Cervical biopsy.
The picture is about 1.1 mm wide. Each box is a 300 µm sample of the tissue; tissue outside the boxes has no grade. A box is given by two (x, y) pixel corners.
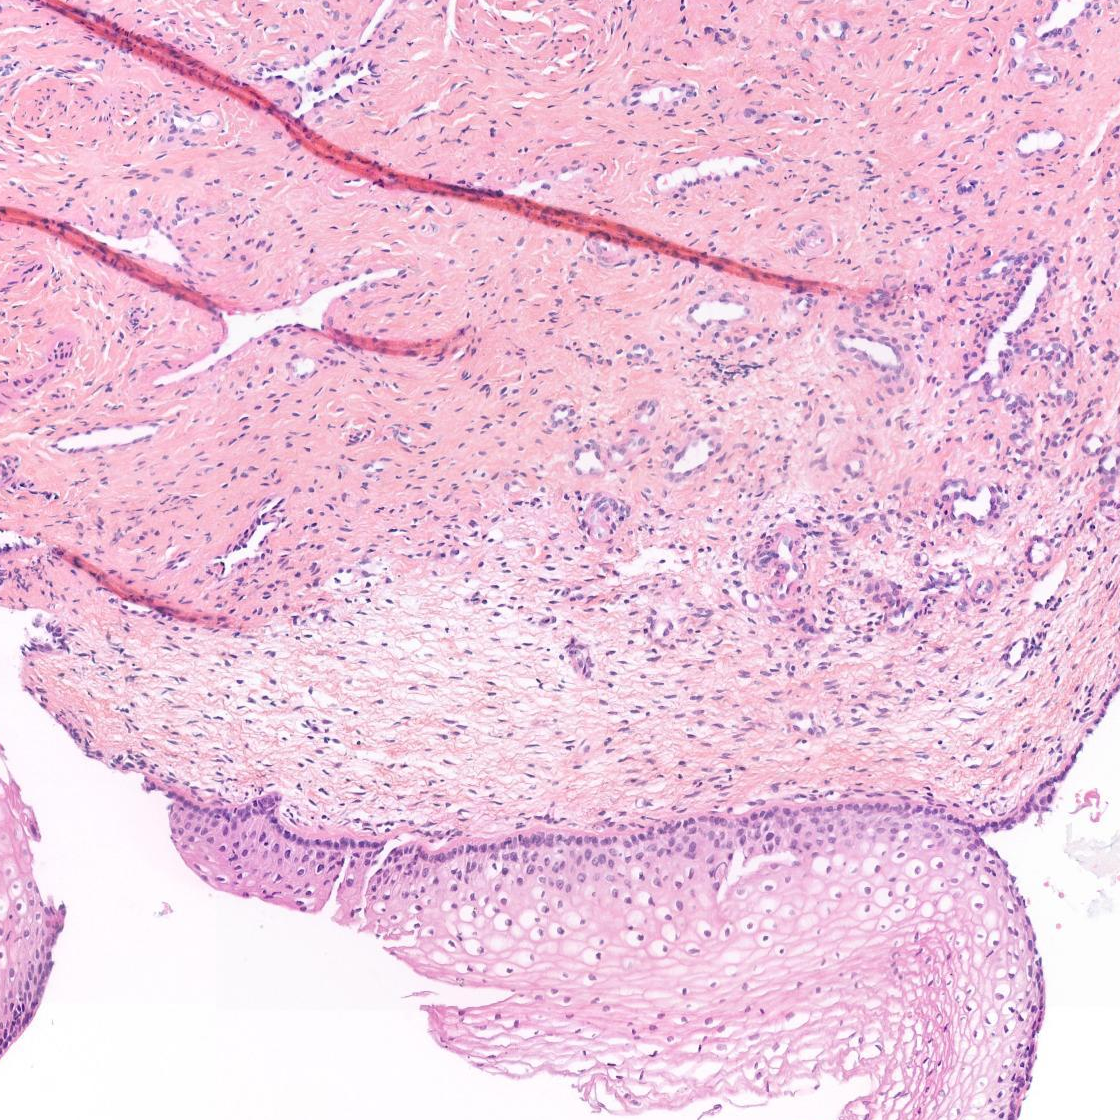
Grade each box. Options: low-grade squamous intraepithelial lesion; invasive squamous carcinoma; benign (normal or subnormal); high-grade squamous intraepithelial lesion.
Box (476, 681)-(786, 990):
Benign (normal or subnormal).